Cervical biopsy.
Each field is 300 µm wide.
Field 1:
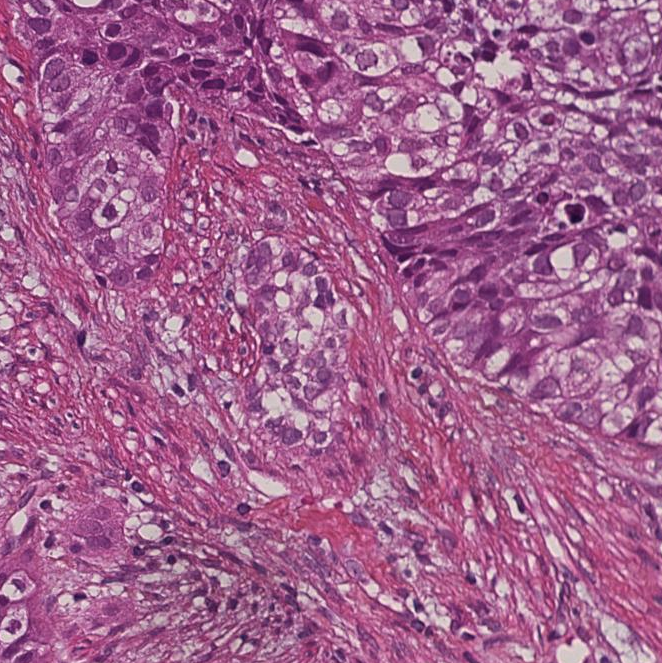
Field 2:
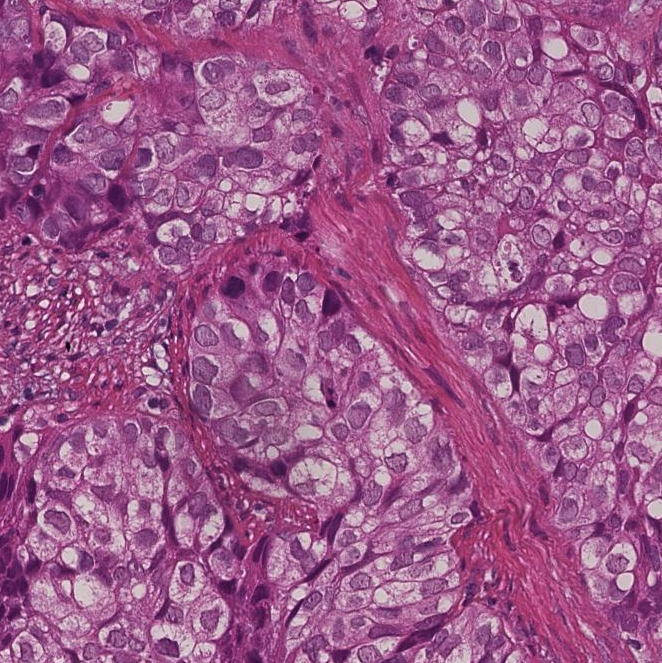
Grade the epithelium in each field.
Field 1: invasive squamous carcinoma.
Field 2: invasive squamous carcinoma.